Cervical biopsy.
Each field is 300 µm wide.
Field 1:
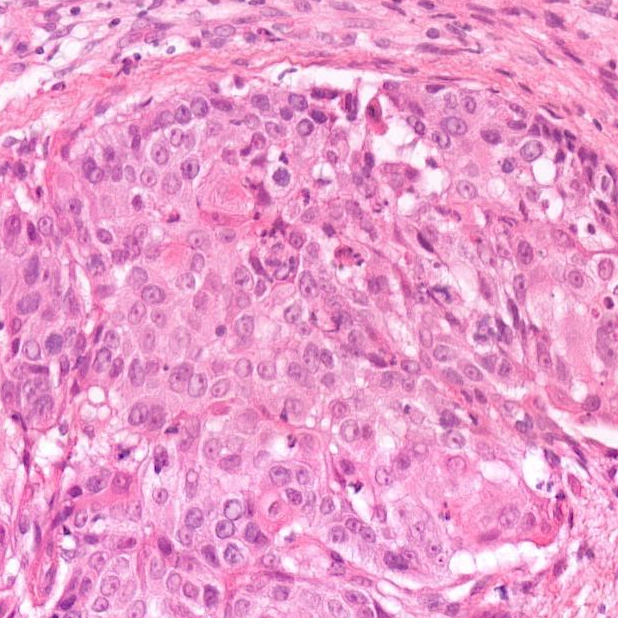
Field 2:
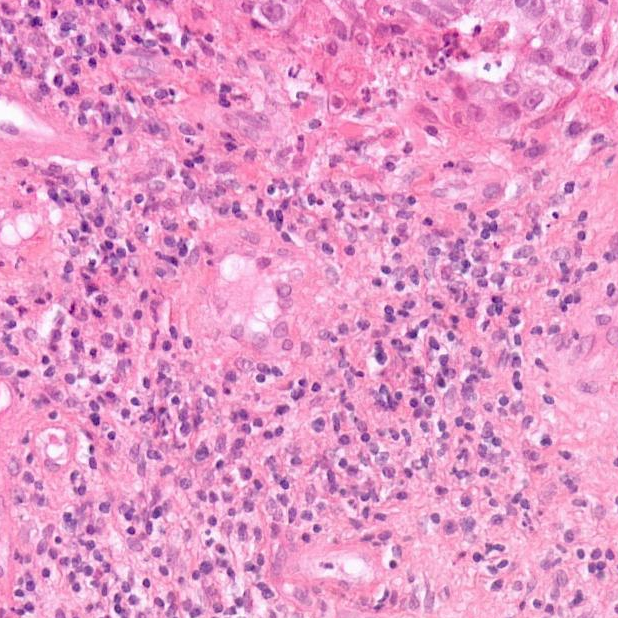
Field 1: invasive squamous carcinoma.
Field 2: invasive squamous carcinoma.